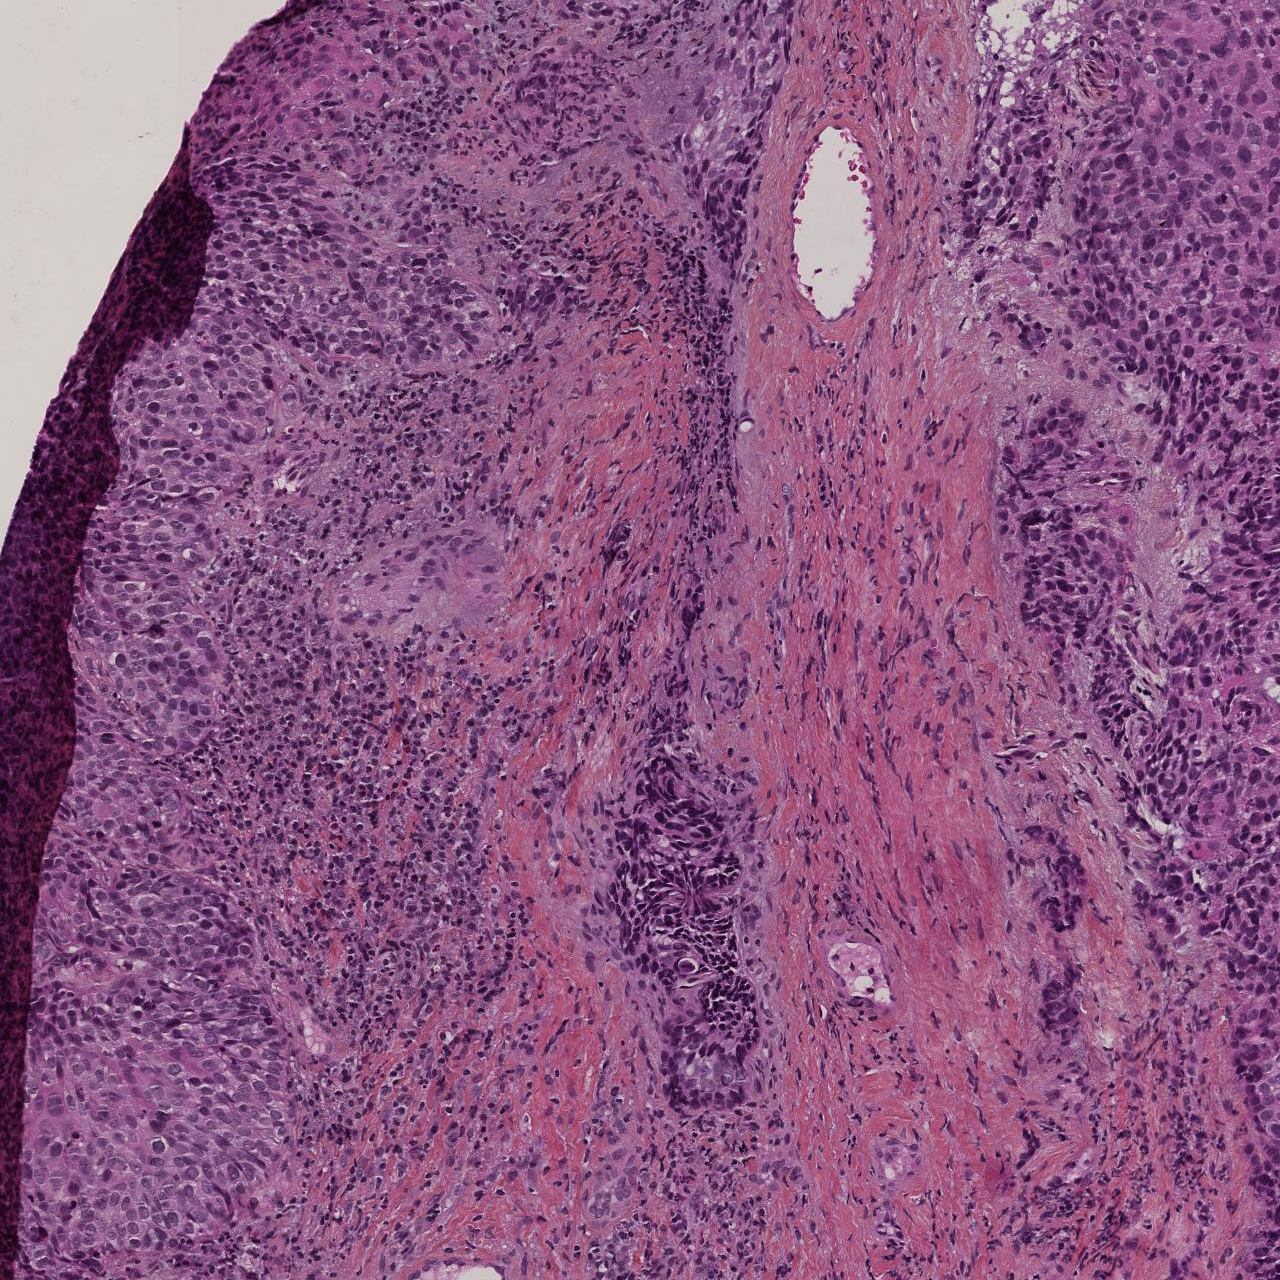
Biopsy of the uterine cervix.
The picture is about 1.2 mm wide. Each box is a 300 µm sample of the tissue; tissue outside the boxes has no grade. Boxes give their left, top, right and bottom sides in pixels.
Invasive squamous carcinoma: left=937, top=387, right=1269, bottom=718; left=551, top=839, right=883, bottom=1170